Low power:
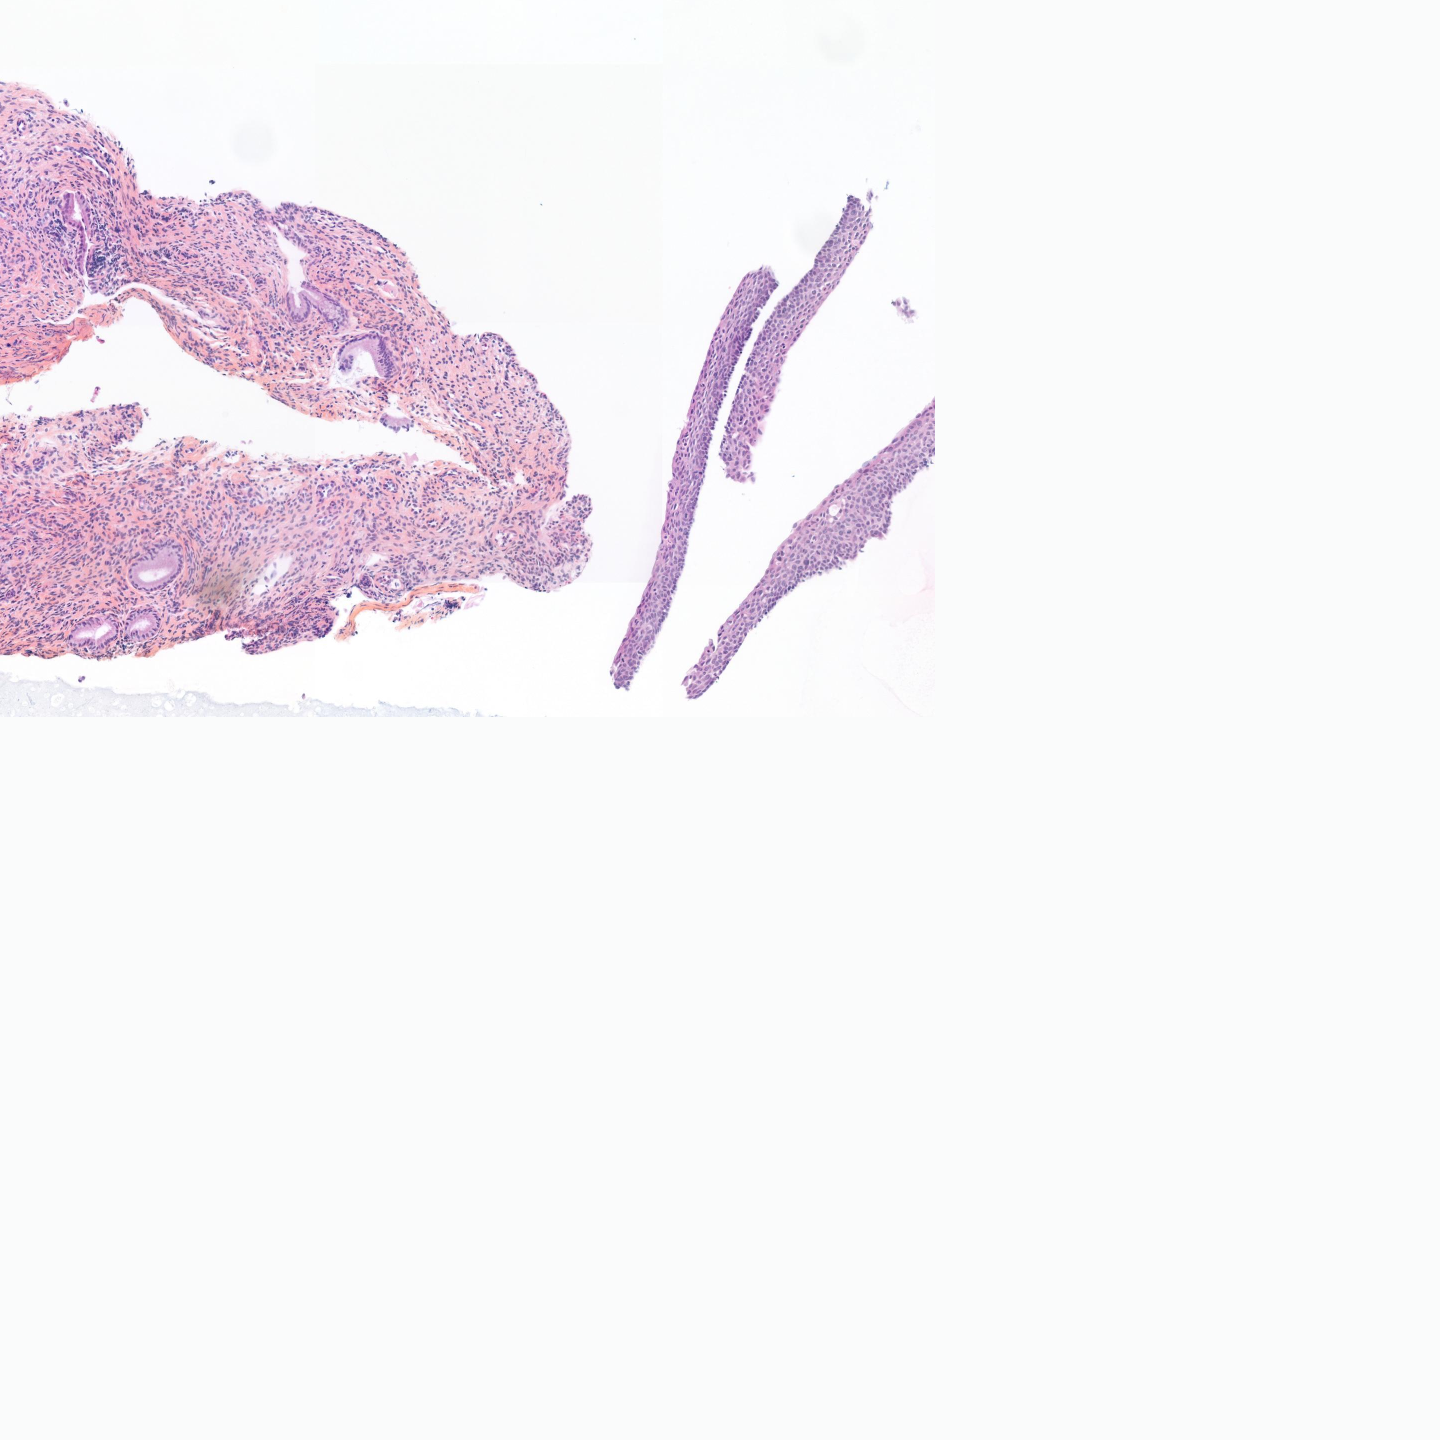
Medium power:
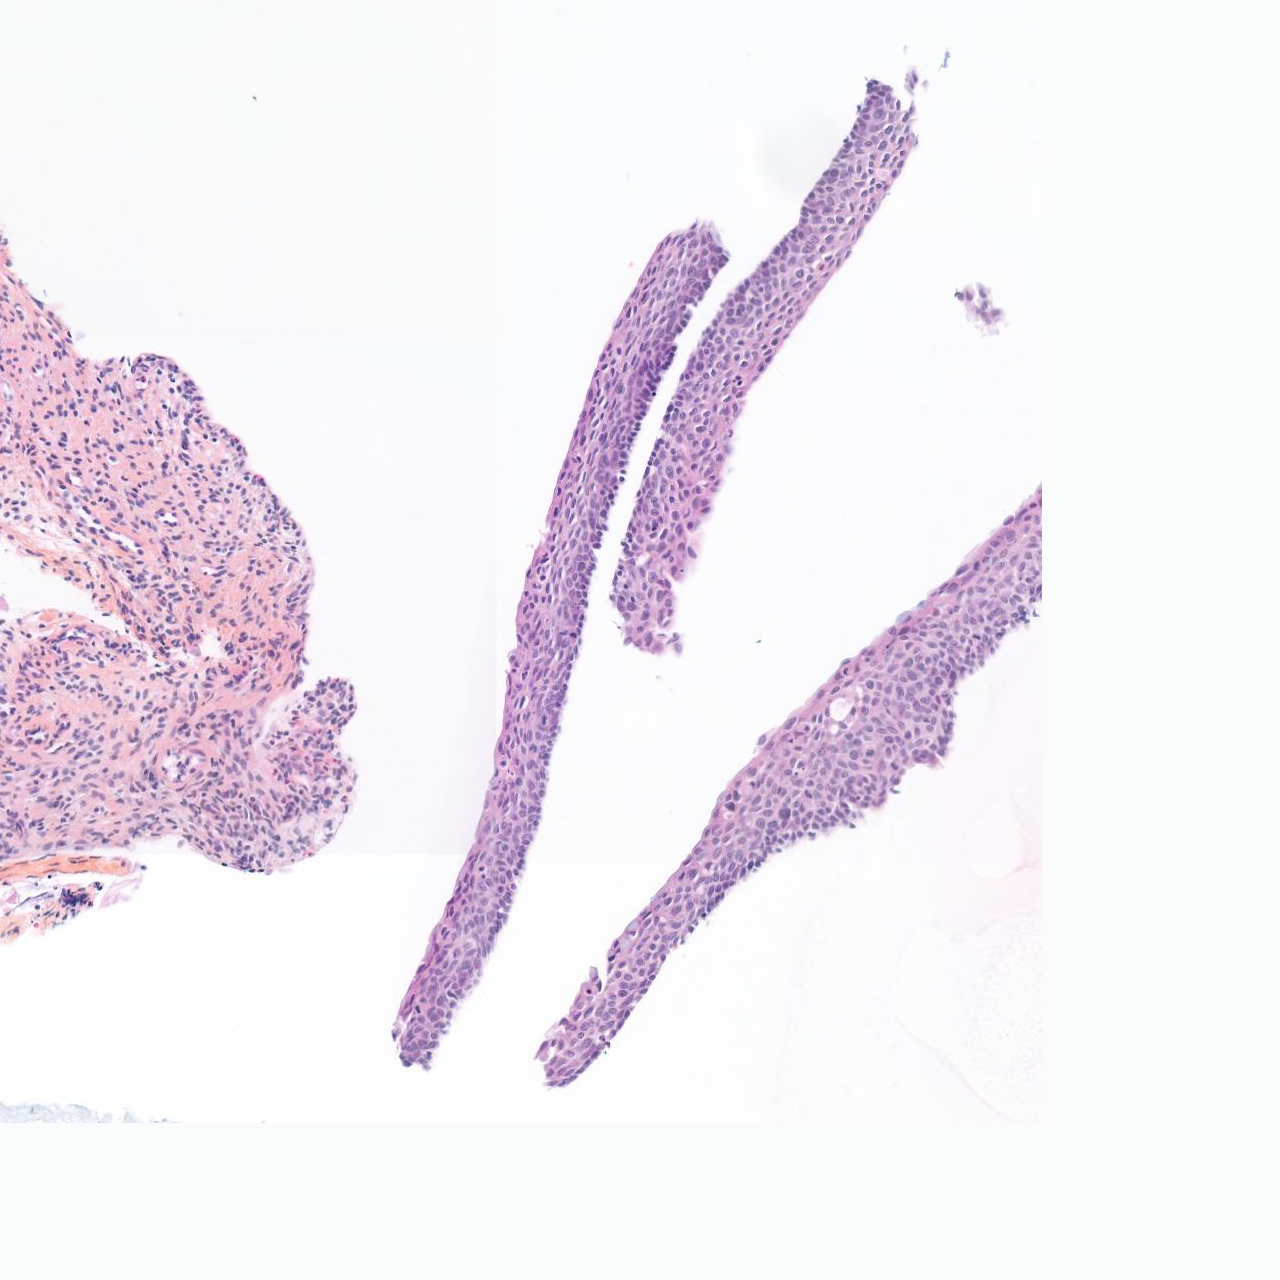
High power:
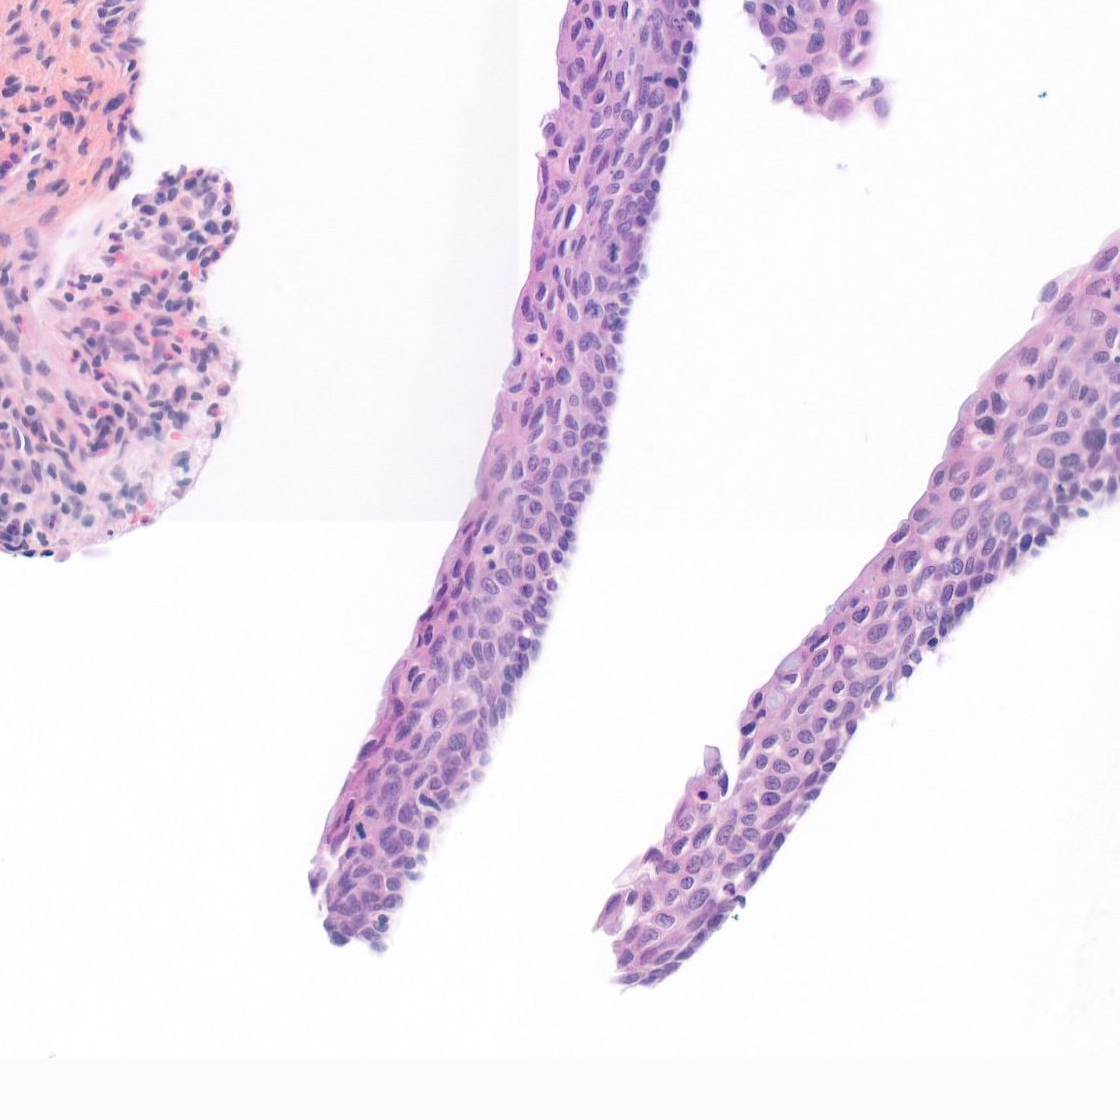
Cervical biopsy.
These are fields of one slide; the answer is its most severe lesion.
Slide grade: HSIL (high-grade squamous intraepithelial lesion).